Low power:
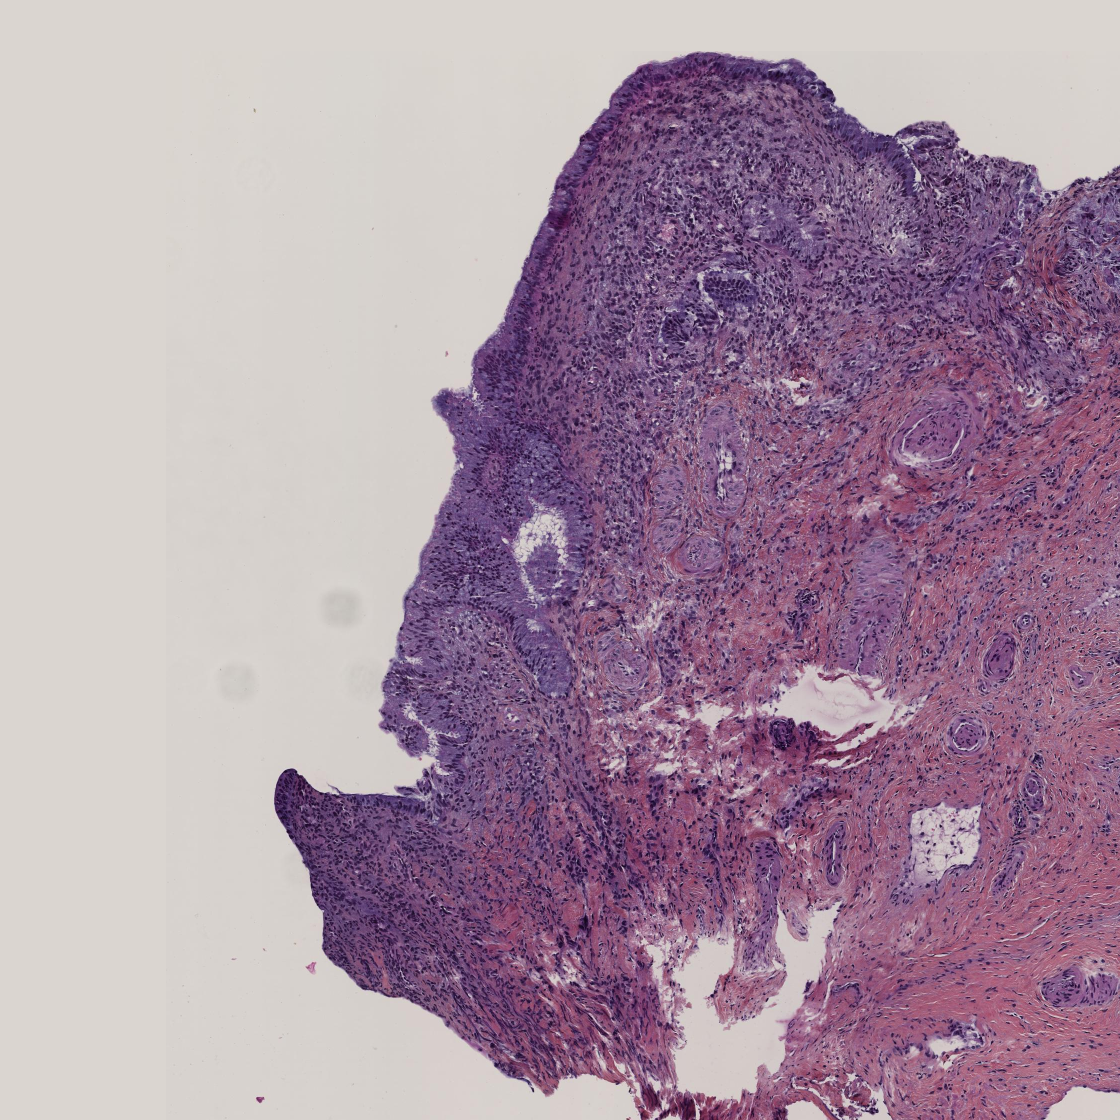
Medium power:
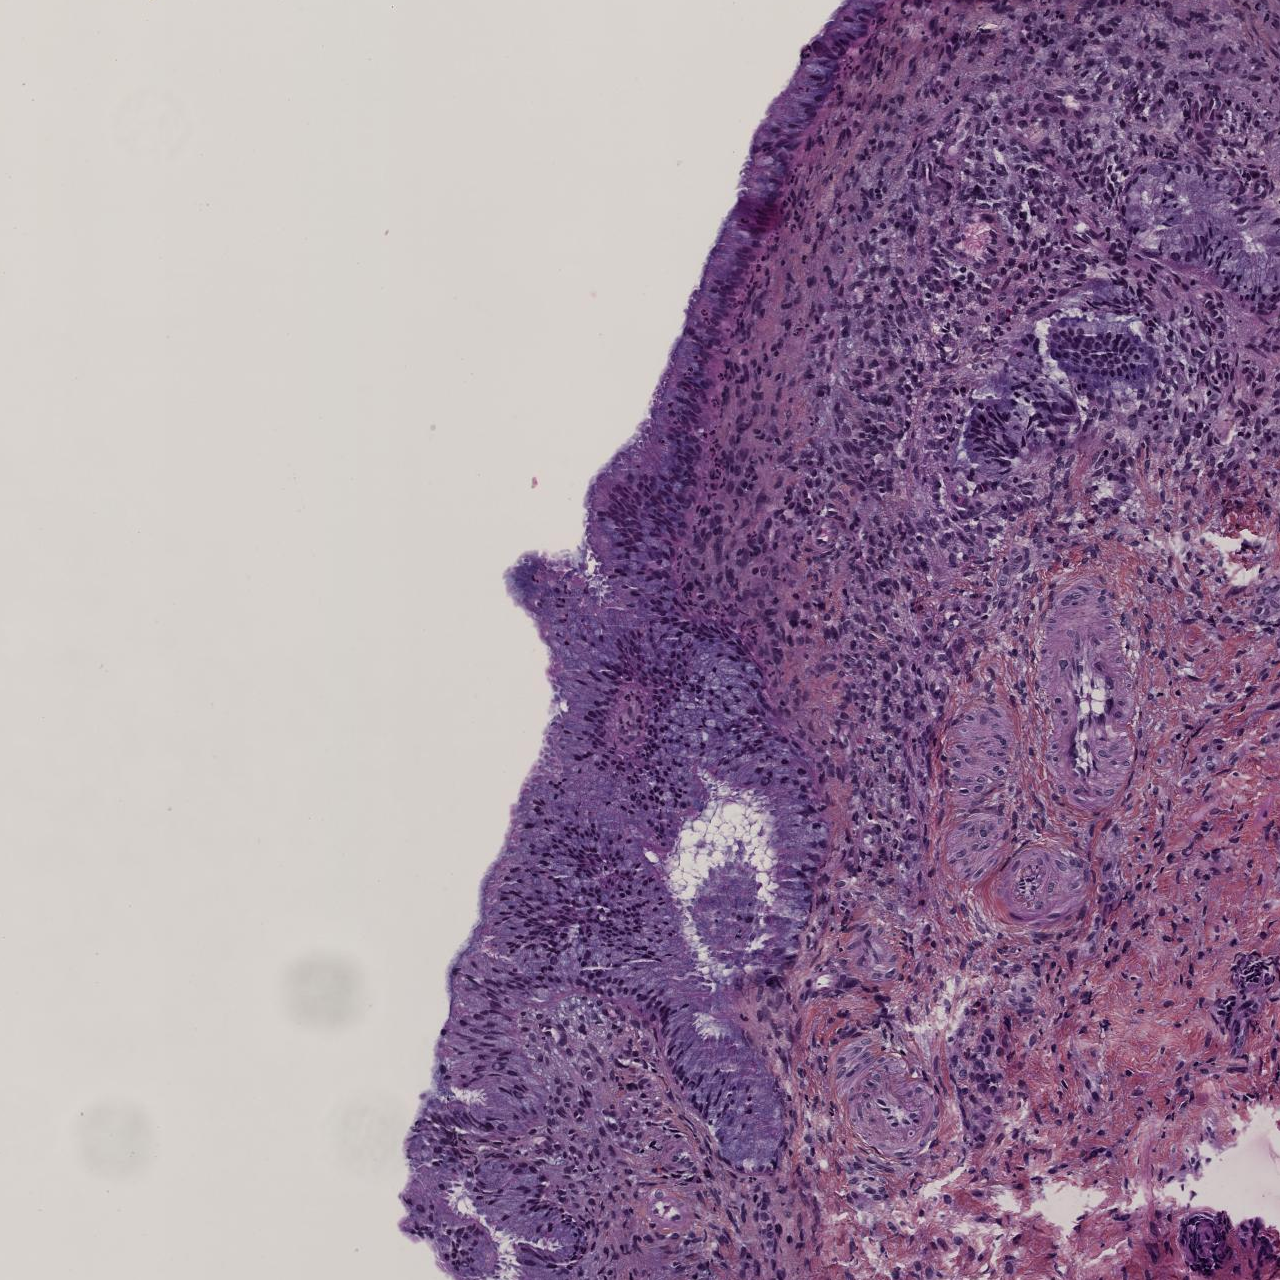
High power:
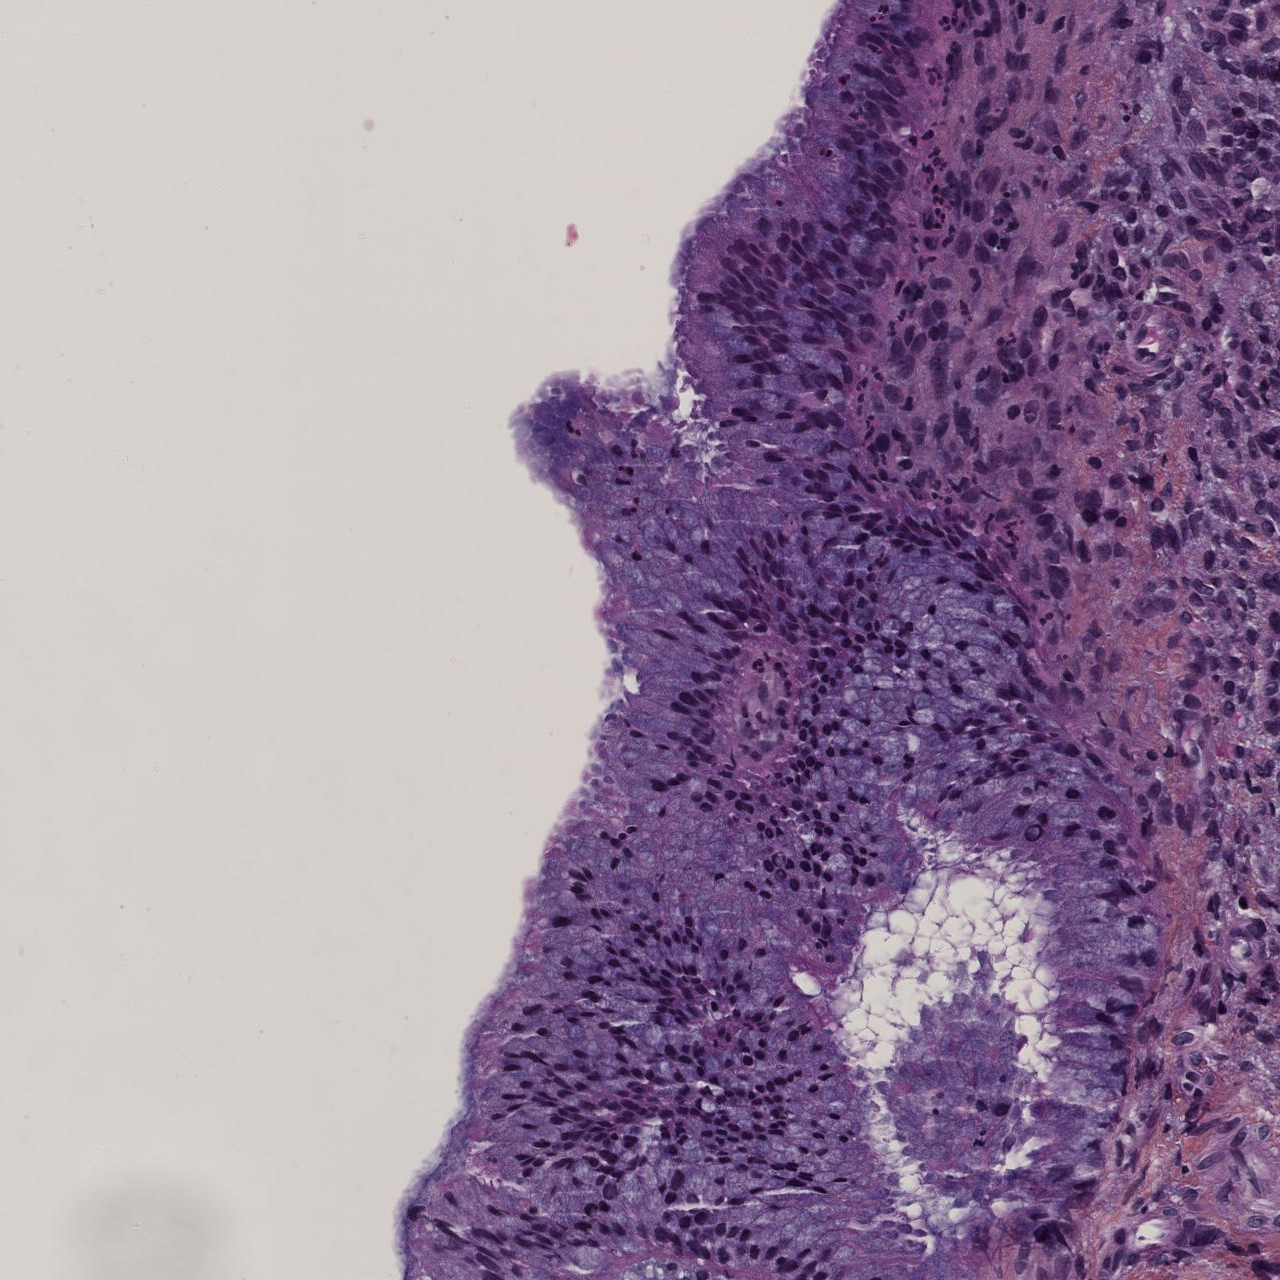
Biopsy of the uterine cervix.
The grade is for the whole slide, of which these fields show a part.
Slide grade: benign.